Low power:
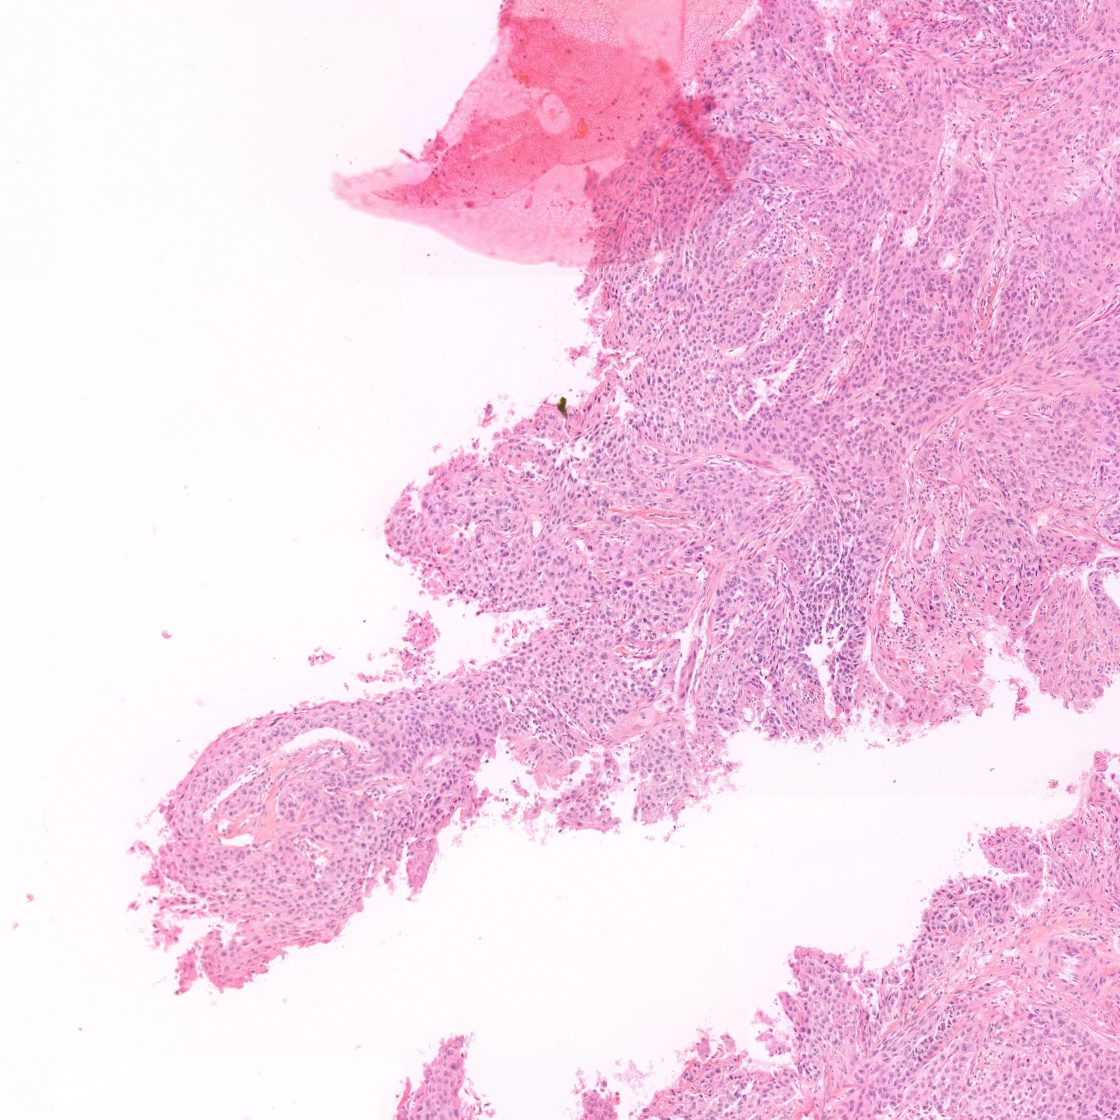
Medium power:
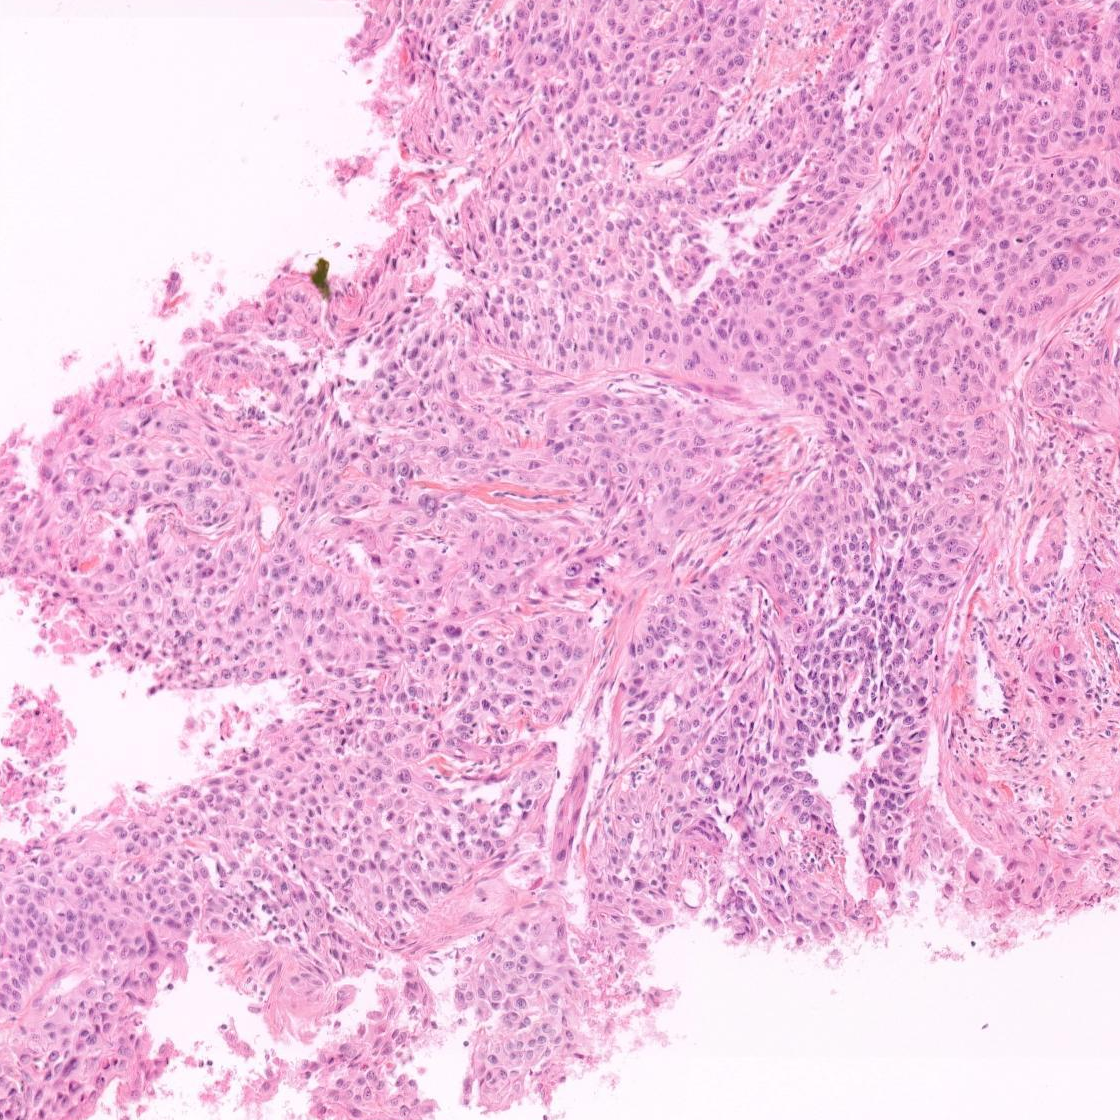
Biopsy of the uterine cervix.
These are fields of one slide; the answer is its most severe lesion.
Most severe finding on the slide: invasive cancer (squamous carcinoma).